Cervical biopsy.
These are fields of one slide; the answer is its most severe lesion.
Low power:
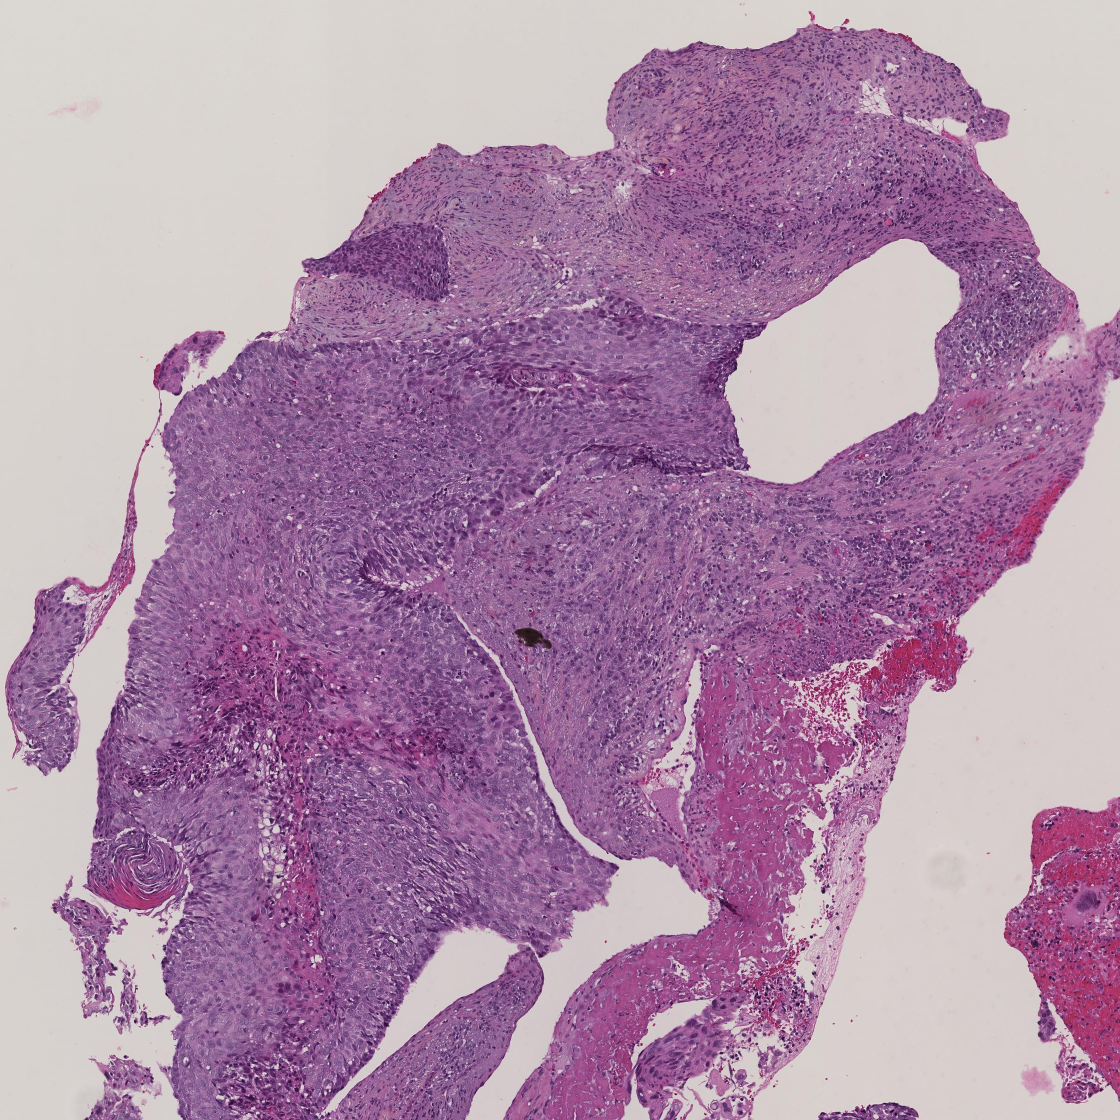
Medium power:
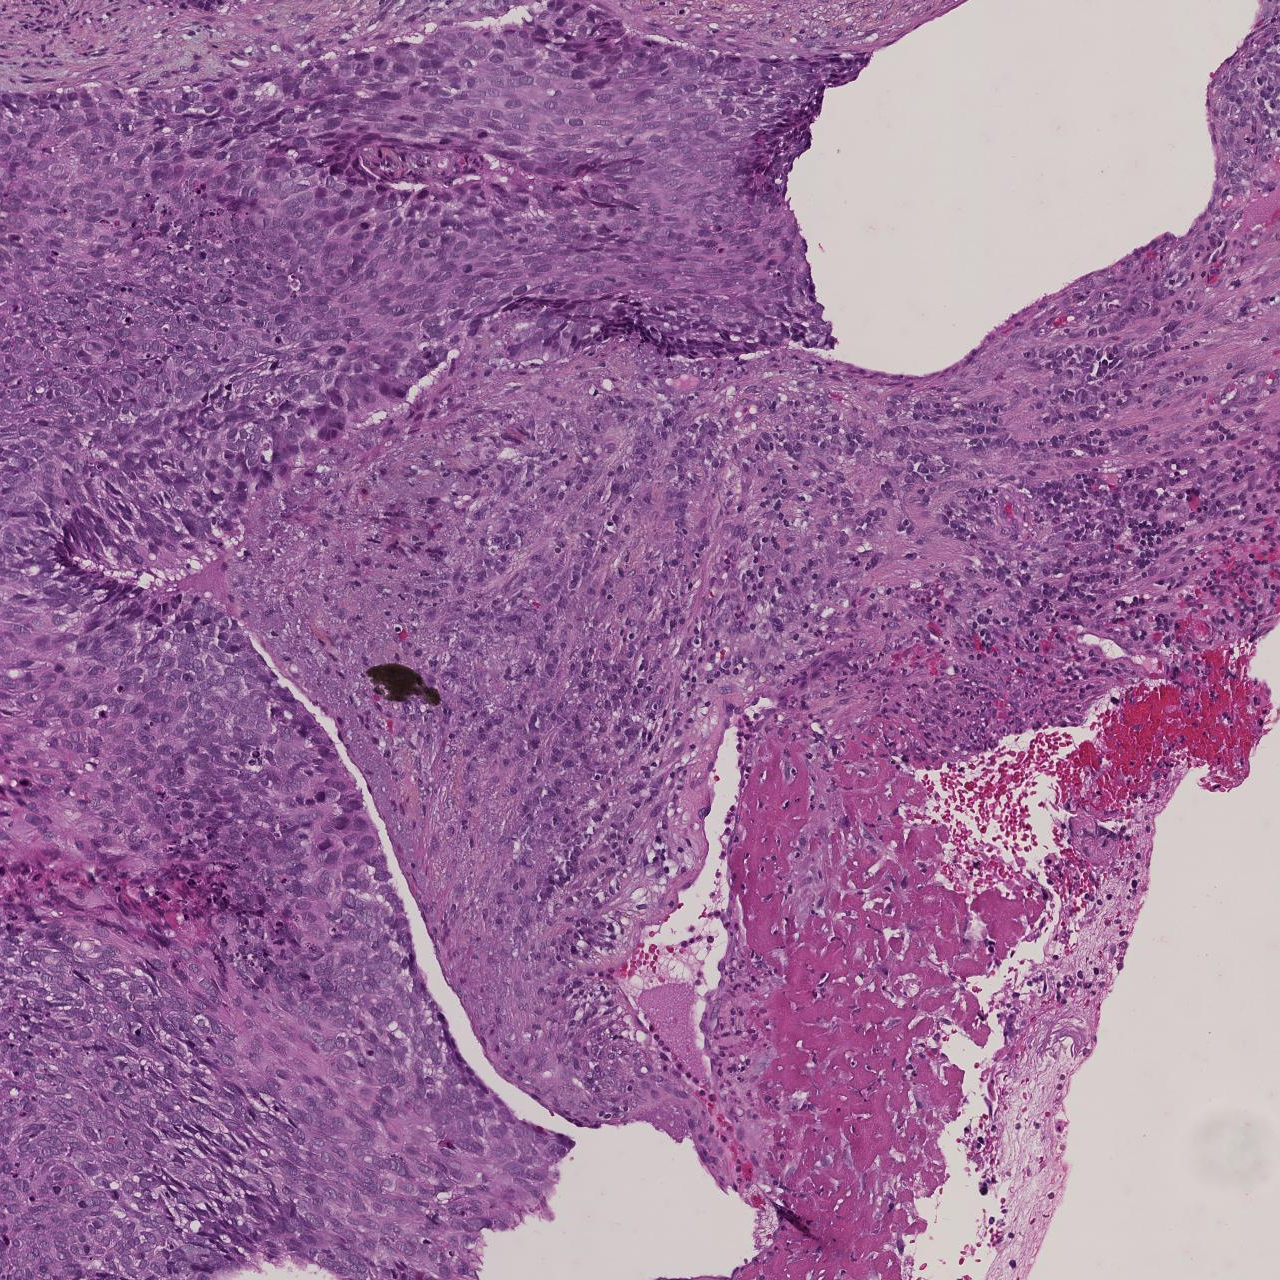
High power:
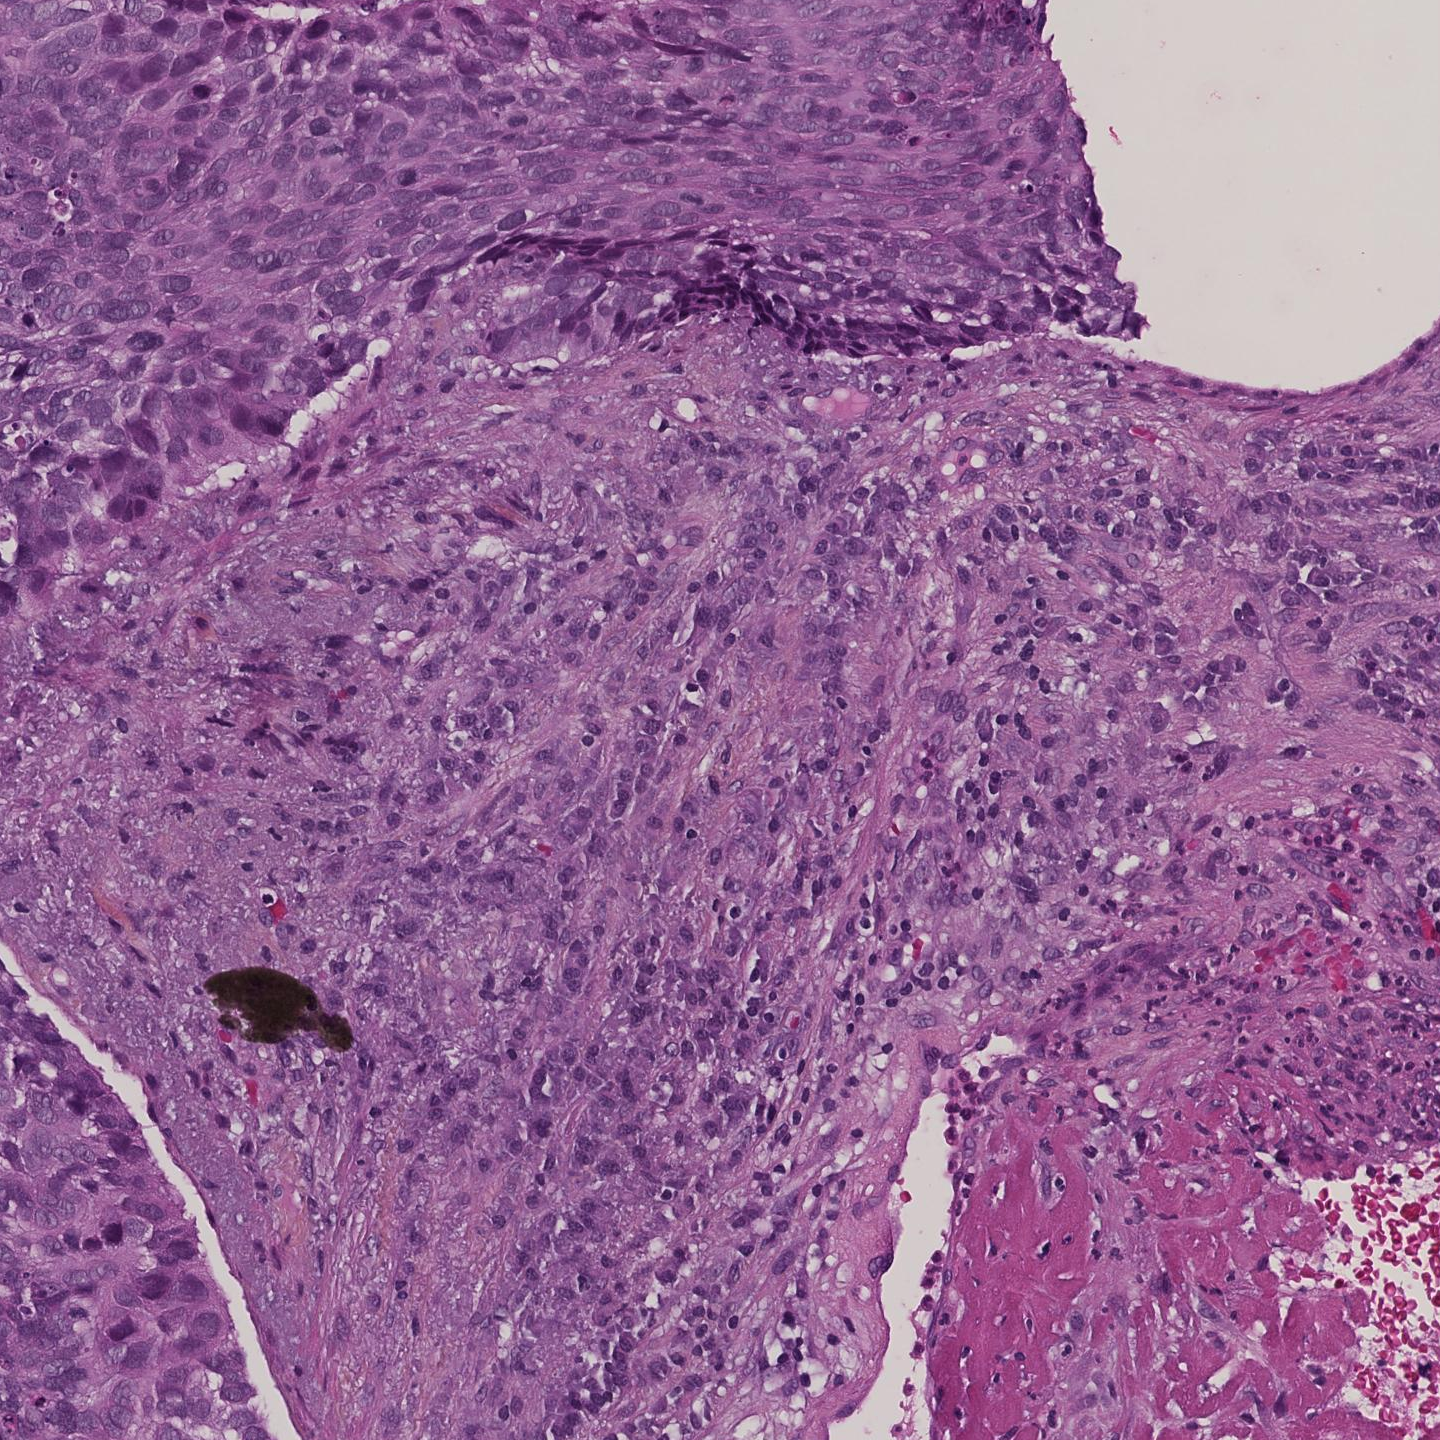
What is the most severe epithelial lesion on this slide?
Slide grade: invasive squamous carcinoma.